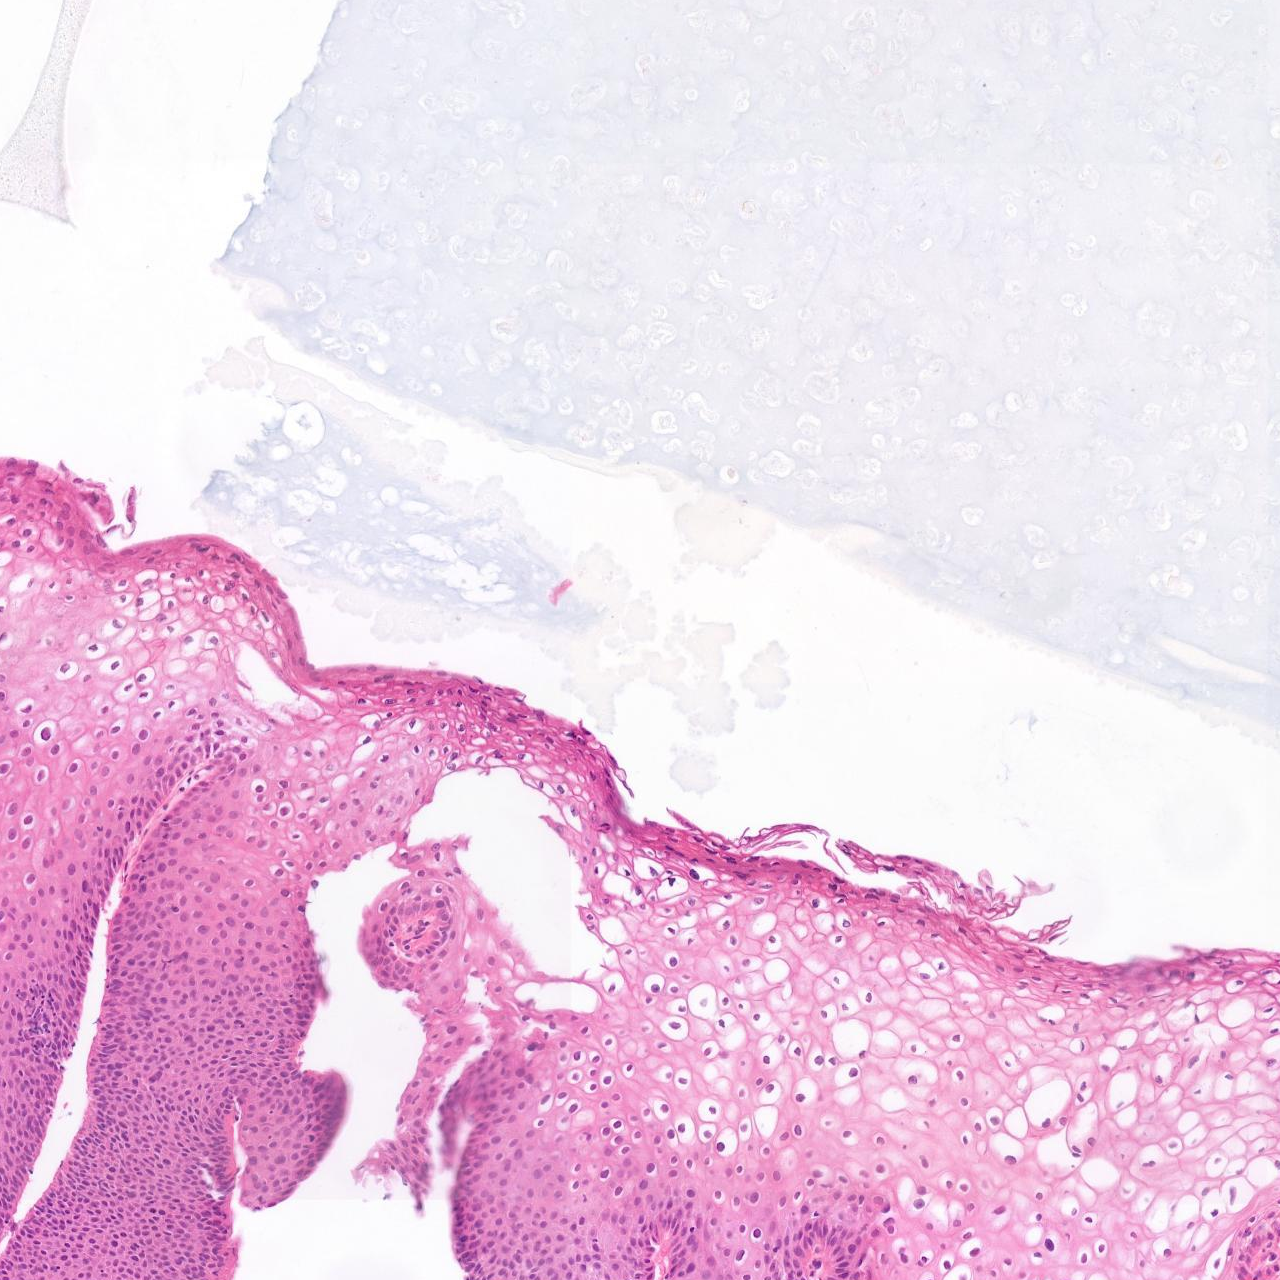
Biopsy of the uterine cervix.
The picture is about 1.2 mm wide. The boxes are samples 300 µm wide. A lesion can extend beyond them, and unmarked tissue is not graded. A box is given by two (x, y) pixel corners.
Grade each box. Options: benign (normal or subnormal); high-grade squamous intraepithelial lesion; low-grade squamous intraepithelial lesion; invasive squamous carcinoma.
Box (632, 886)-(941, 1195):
Low-grade squamous intraepithelial lesion.
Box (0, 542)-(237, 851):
Low-grade squamous intraepithelial lesion.